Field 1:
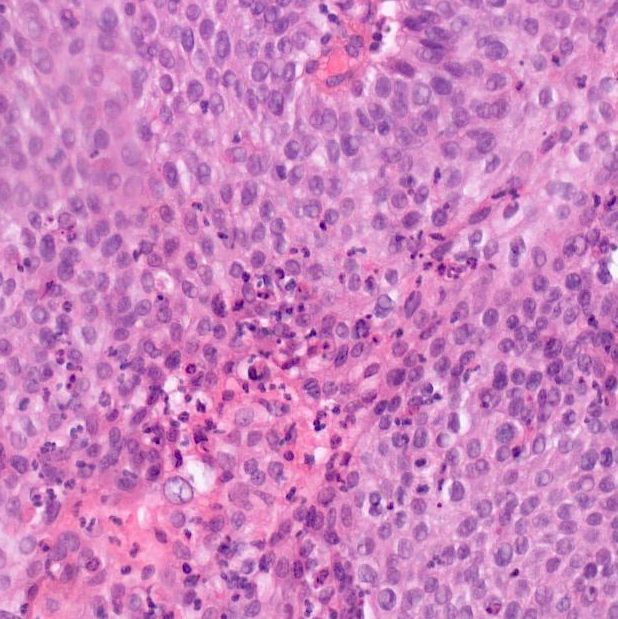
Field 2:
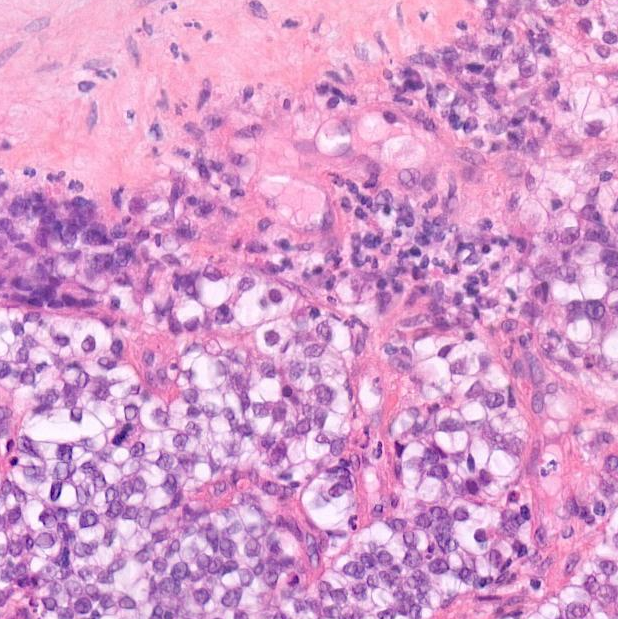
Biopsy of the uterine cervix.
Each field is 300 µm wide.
Field 1: invasive cancer (squamous carcinoma).
Field 2: invasive cancer (squamous carcinoma).